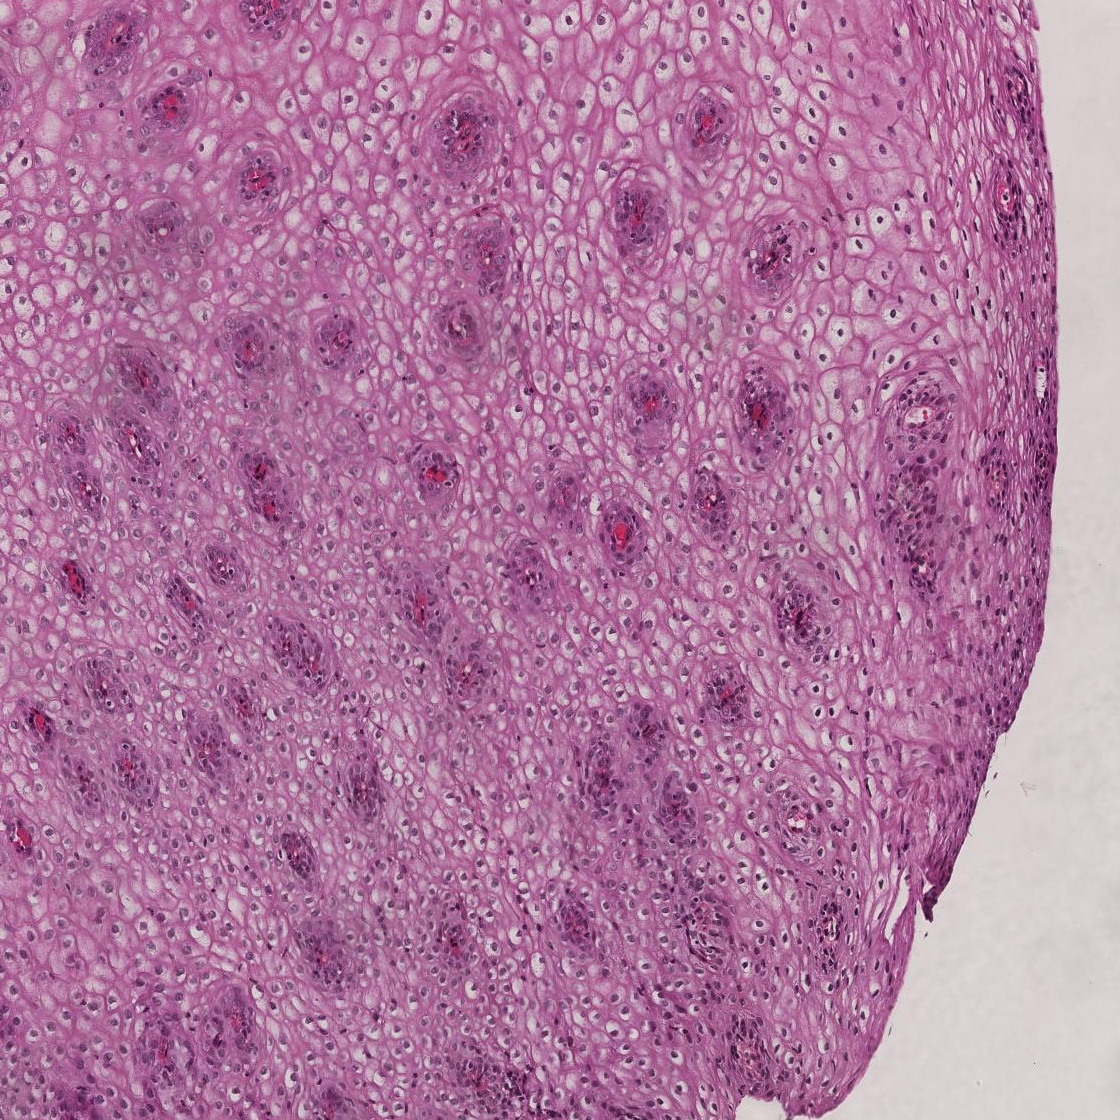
Biopsy of the uterine cervix.
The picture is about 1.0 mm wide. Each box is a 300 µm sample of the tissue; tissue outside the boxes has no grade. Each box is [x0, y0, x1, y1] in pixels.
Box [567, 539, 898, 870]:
Benign.